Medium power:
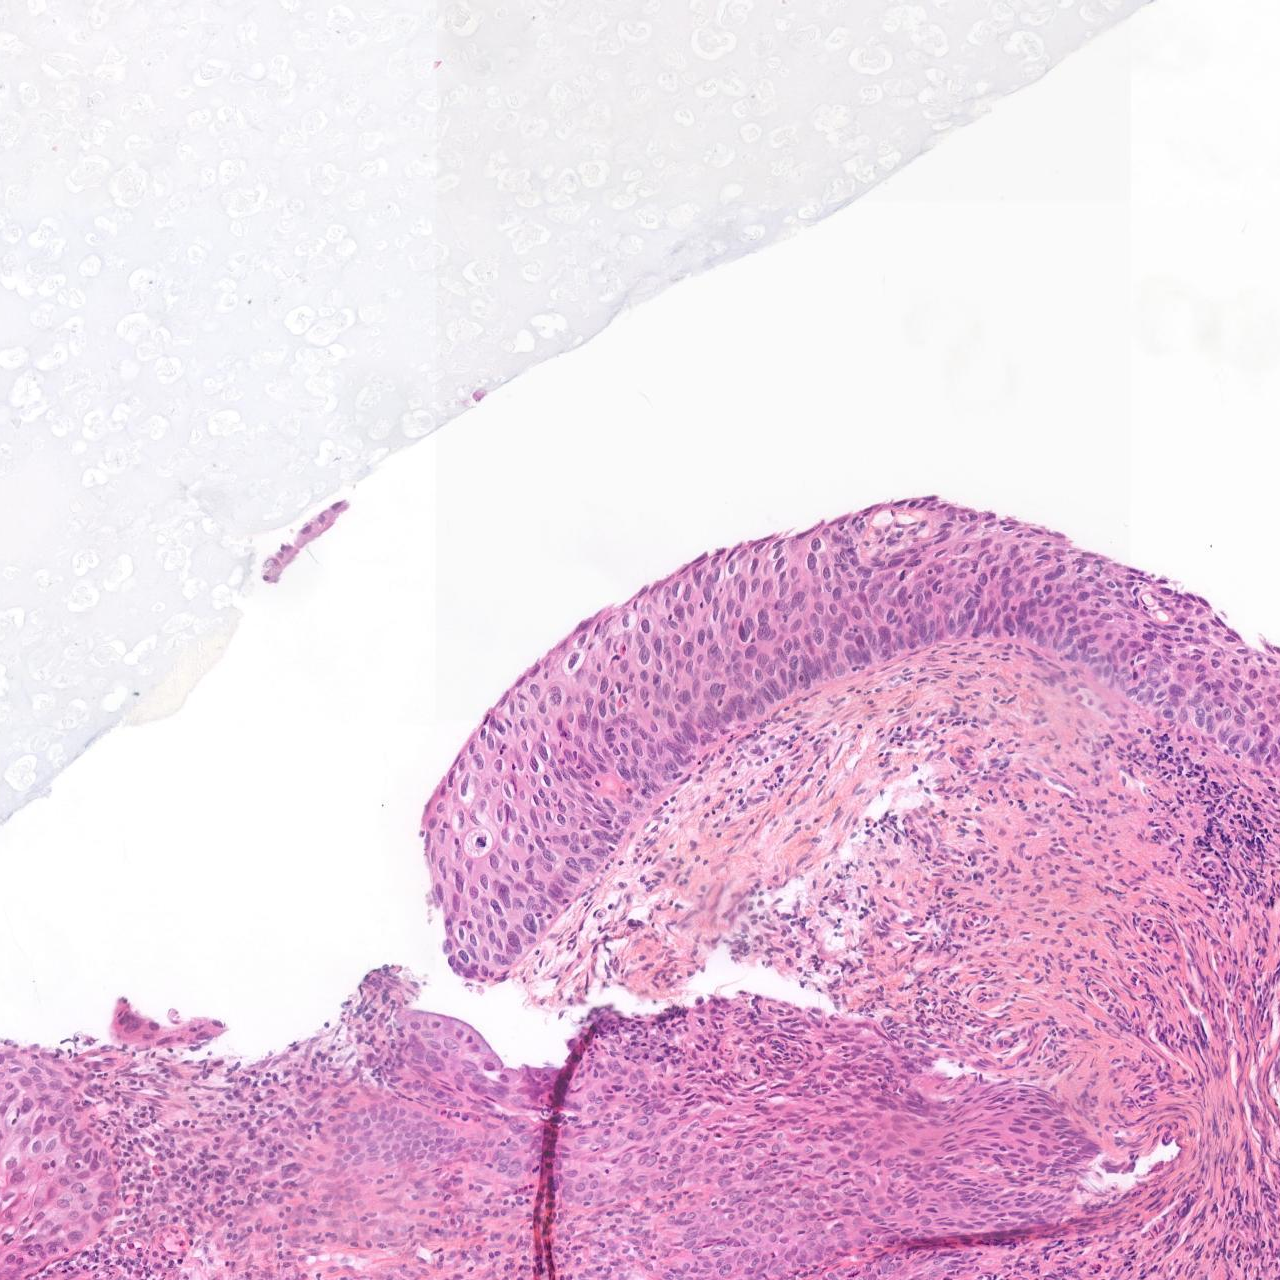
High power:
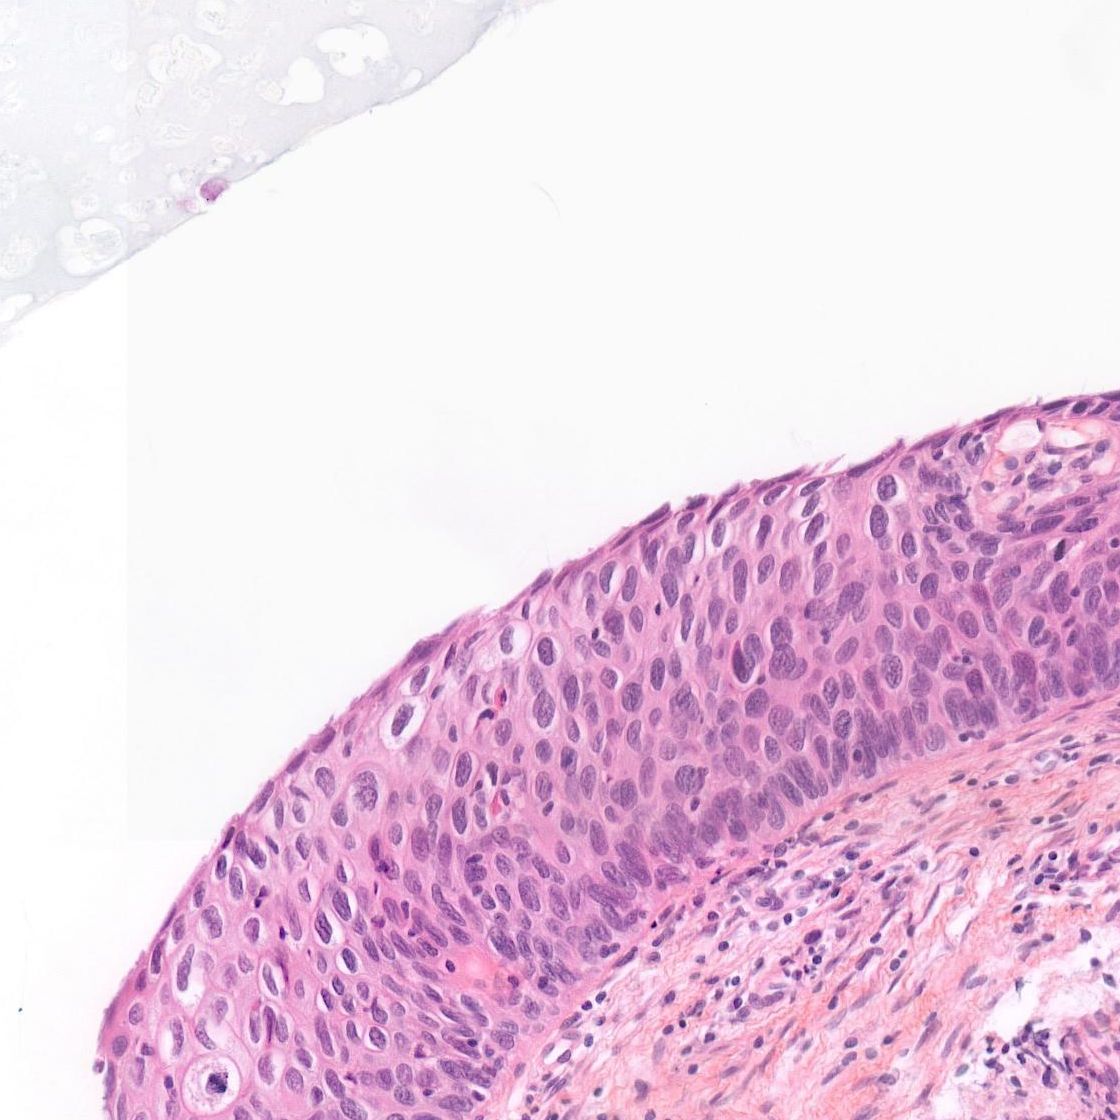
Cervical biopsy.
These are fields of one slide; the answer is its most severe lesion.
Slide grade: high-grade squamous intraepithelial lesion.